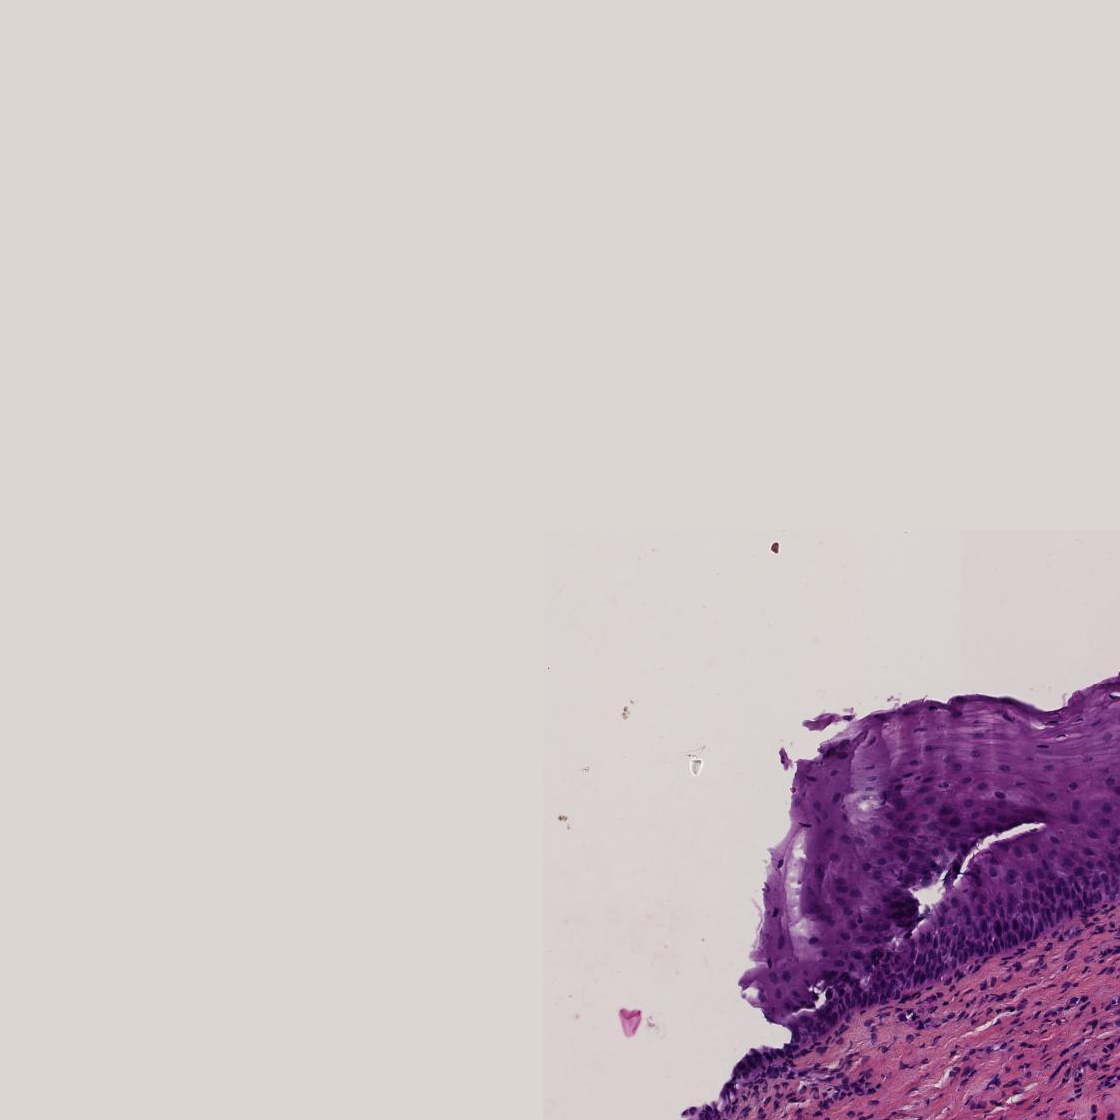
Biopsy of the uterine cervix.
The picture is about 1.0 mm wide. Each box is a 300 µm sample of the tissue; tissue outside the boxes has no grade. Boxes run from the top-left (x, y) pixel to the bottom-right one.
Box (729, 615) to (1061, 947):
Benign (normal or subnormal).